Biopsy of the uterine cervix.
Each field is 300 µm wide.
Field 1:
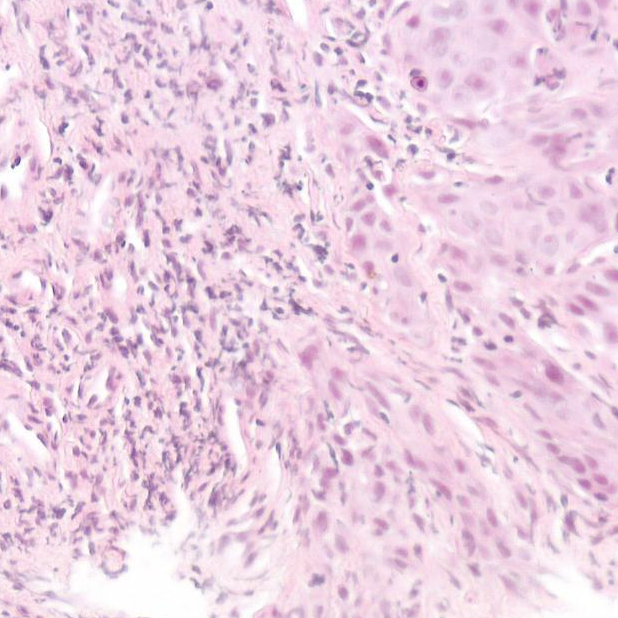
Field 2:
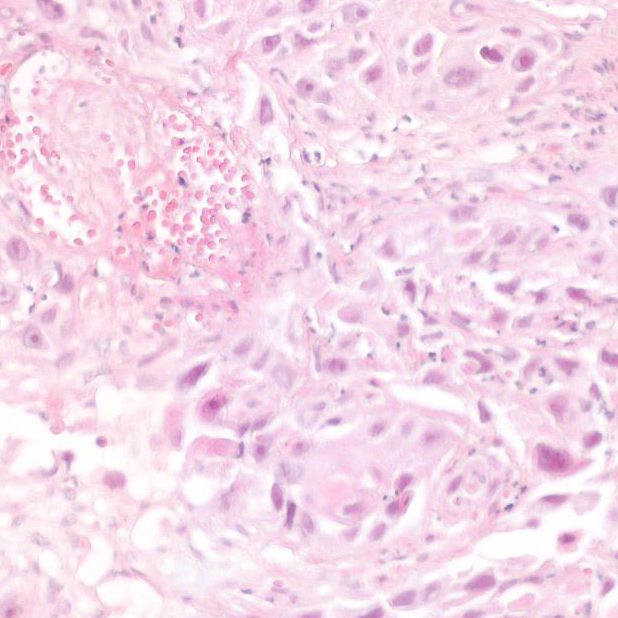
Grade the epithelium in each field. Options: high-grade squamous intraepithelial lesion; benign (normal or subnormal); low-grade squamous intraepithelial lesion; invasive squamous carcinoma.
Field 1: invasive squamous carcinoma.
Field 2: invasive squamous carcinoma.